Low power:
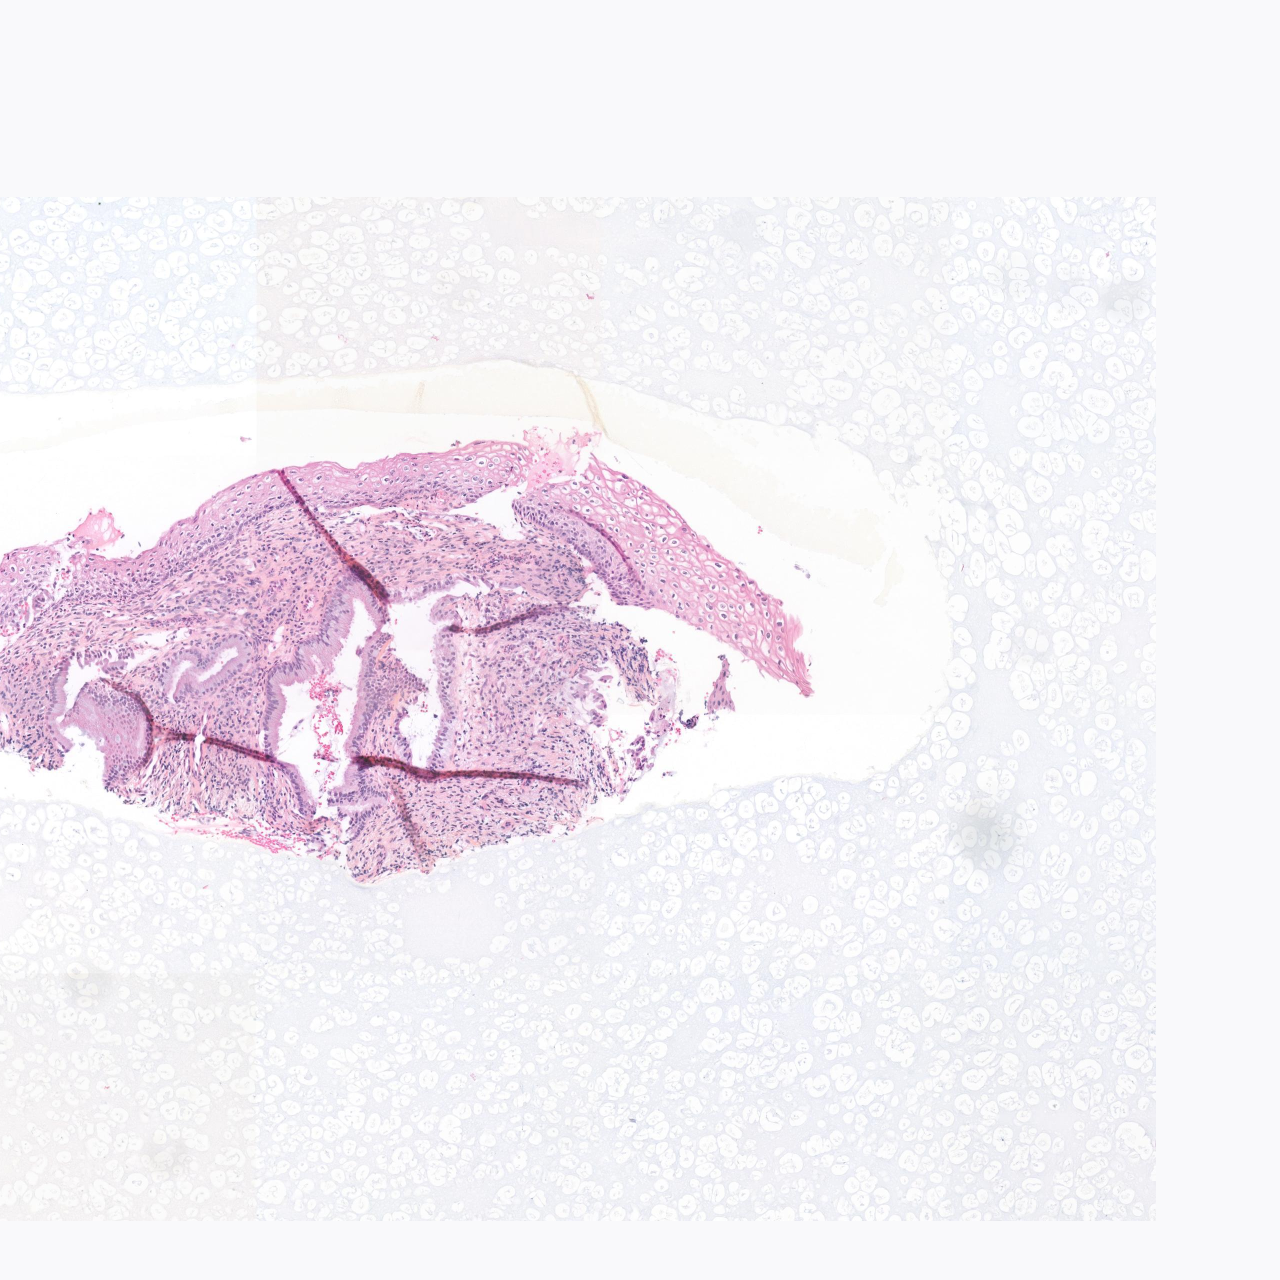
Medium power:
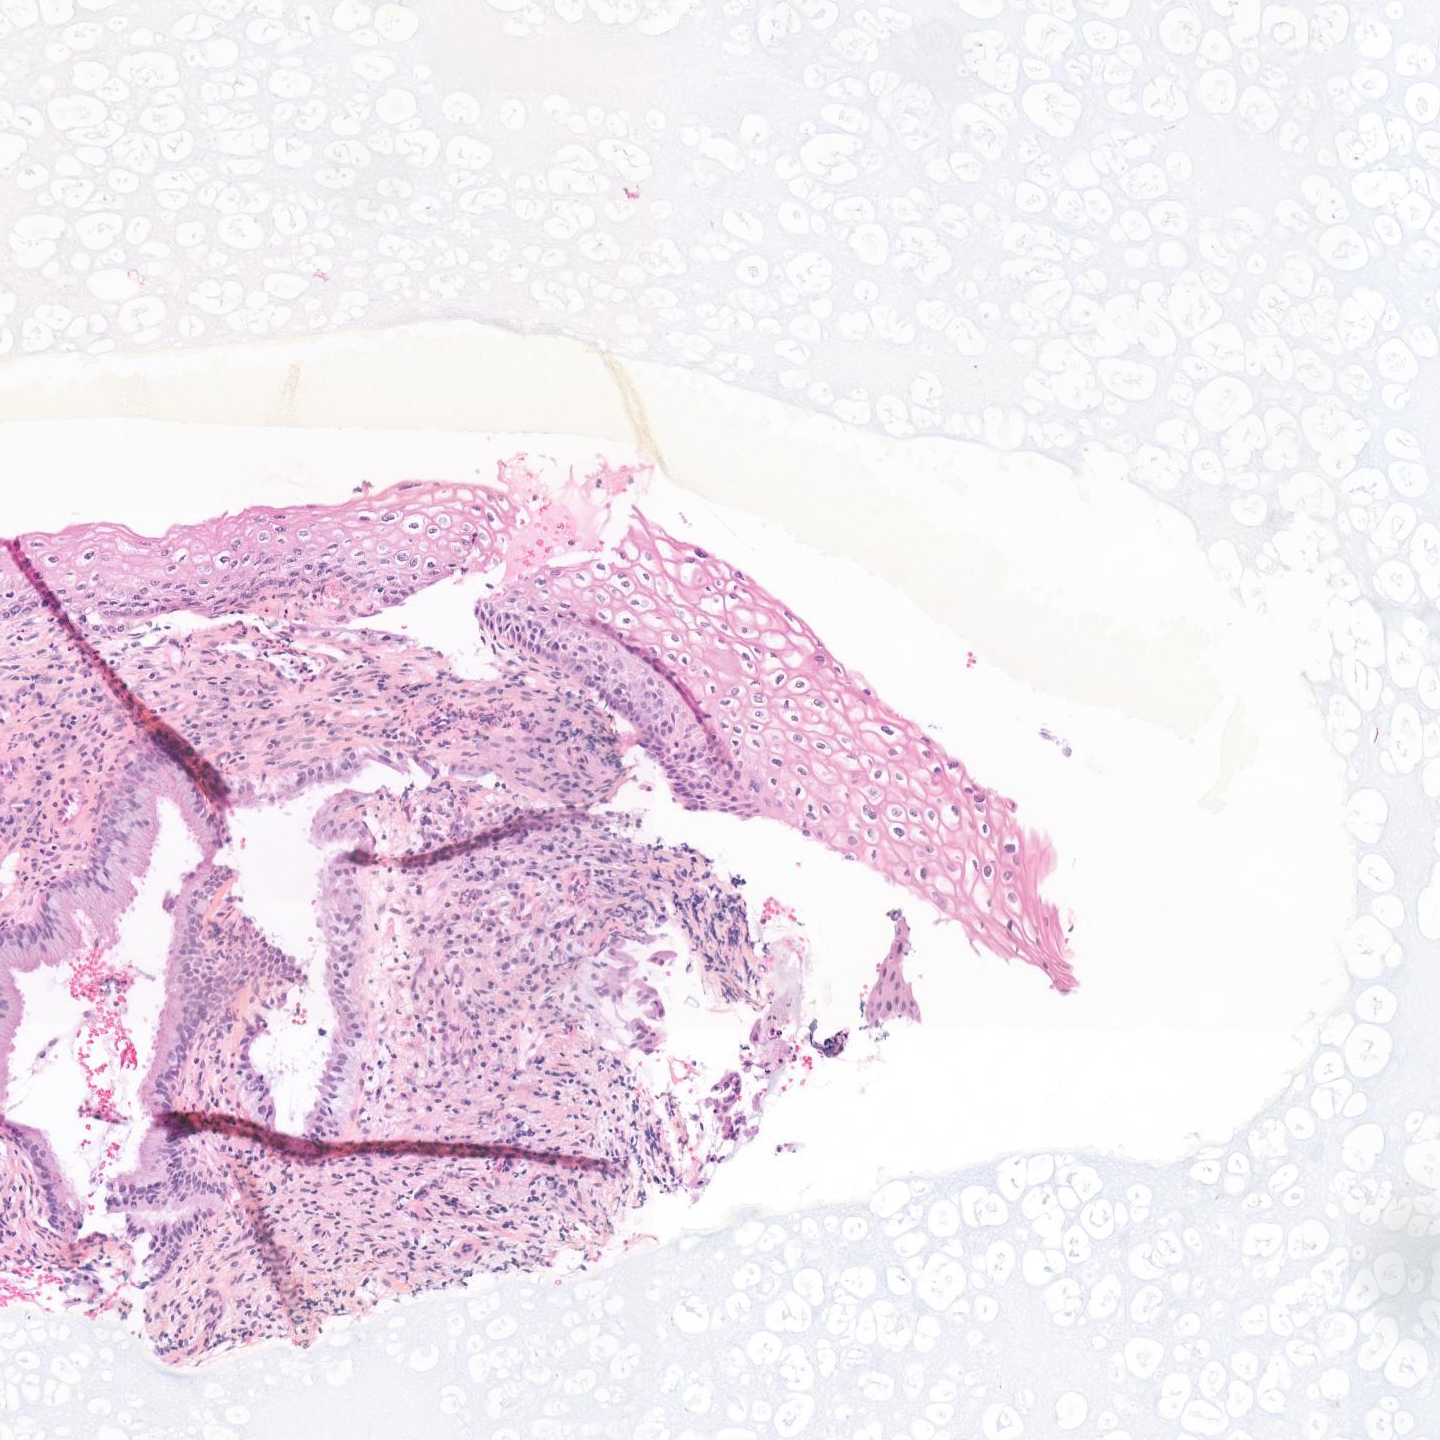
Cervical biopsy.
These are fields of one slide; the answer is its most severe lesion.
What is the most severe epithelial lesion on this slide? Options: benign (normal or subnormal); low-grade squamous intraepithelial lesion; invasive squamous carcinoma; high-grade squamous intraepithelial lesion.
Low-grade squamous intraepithelial lesion.